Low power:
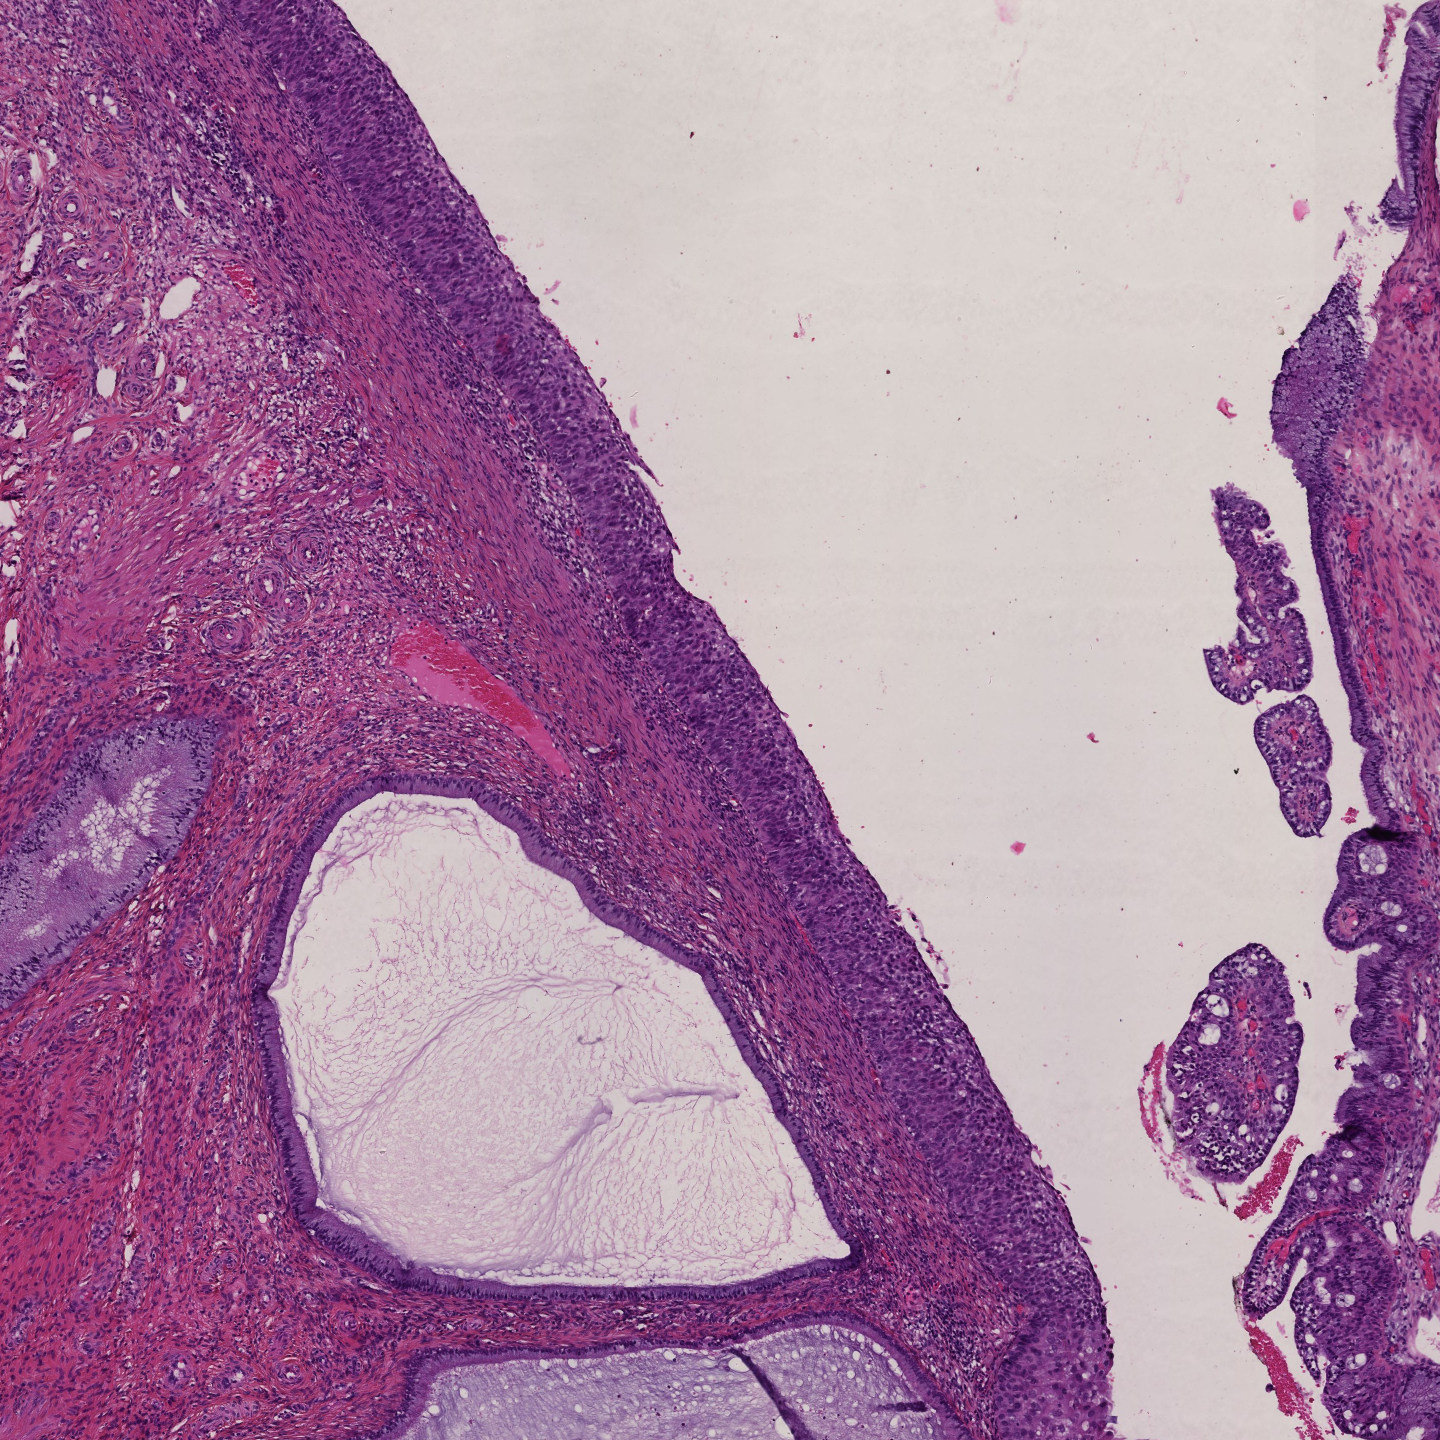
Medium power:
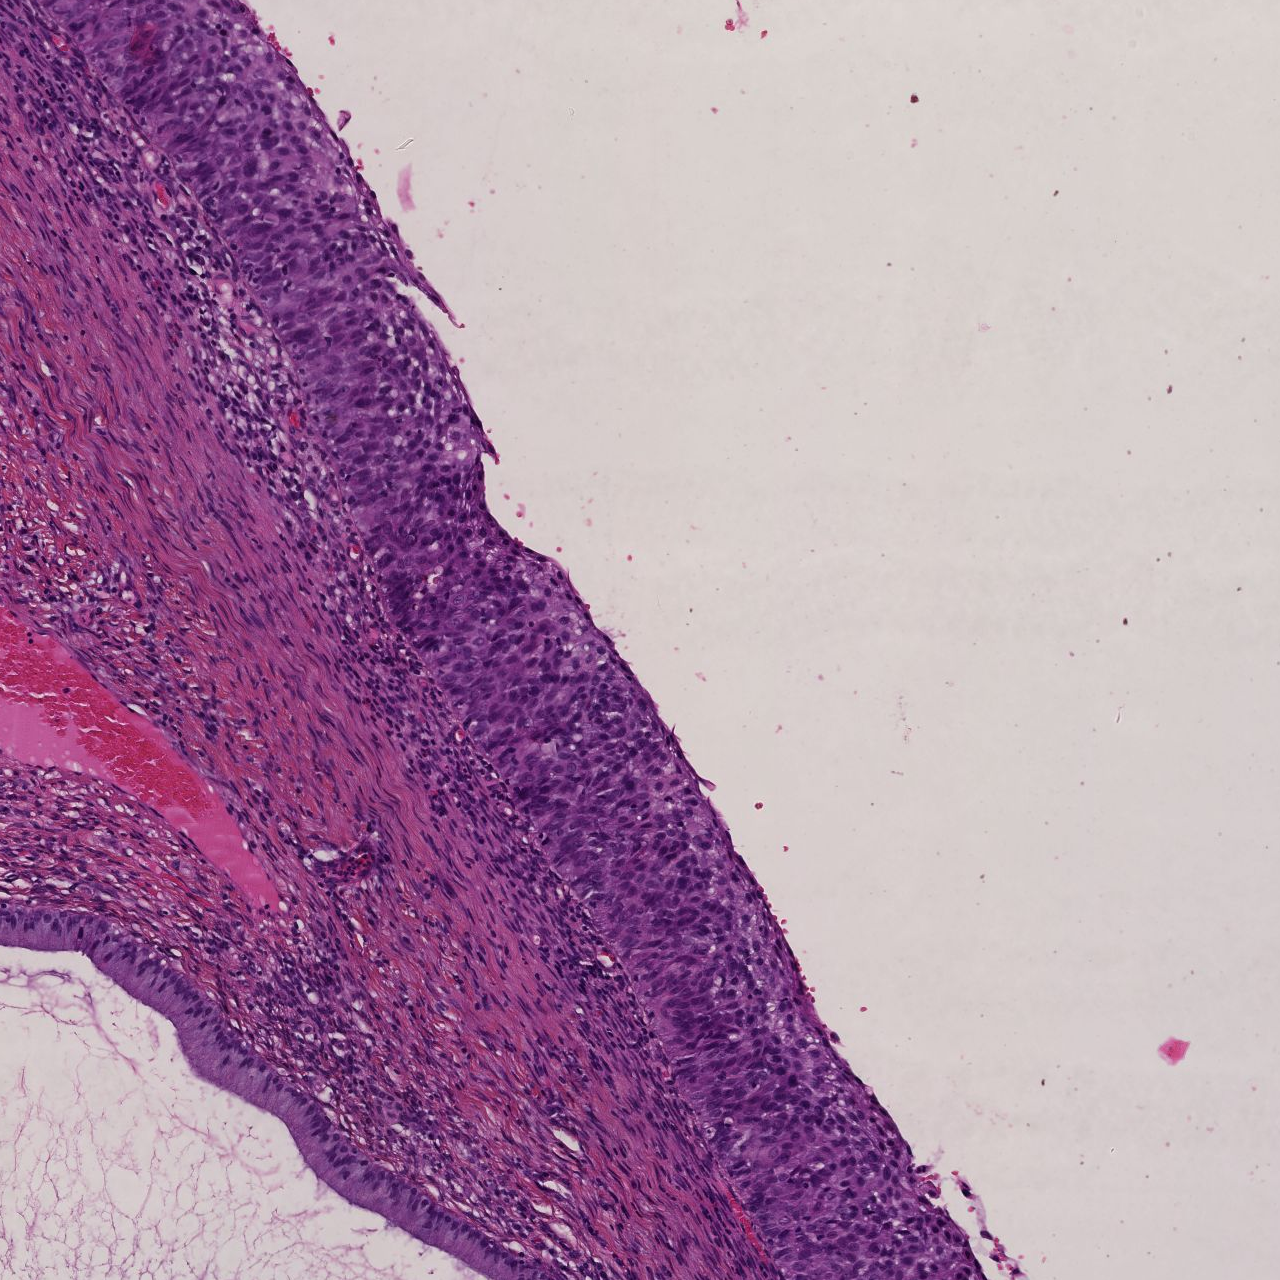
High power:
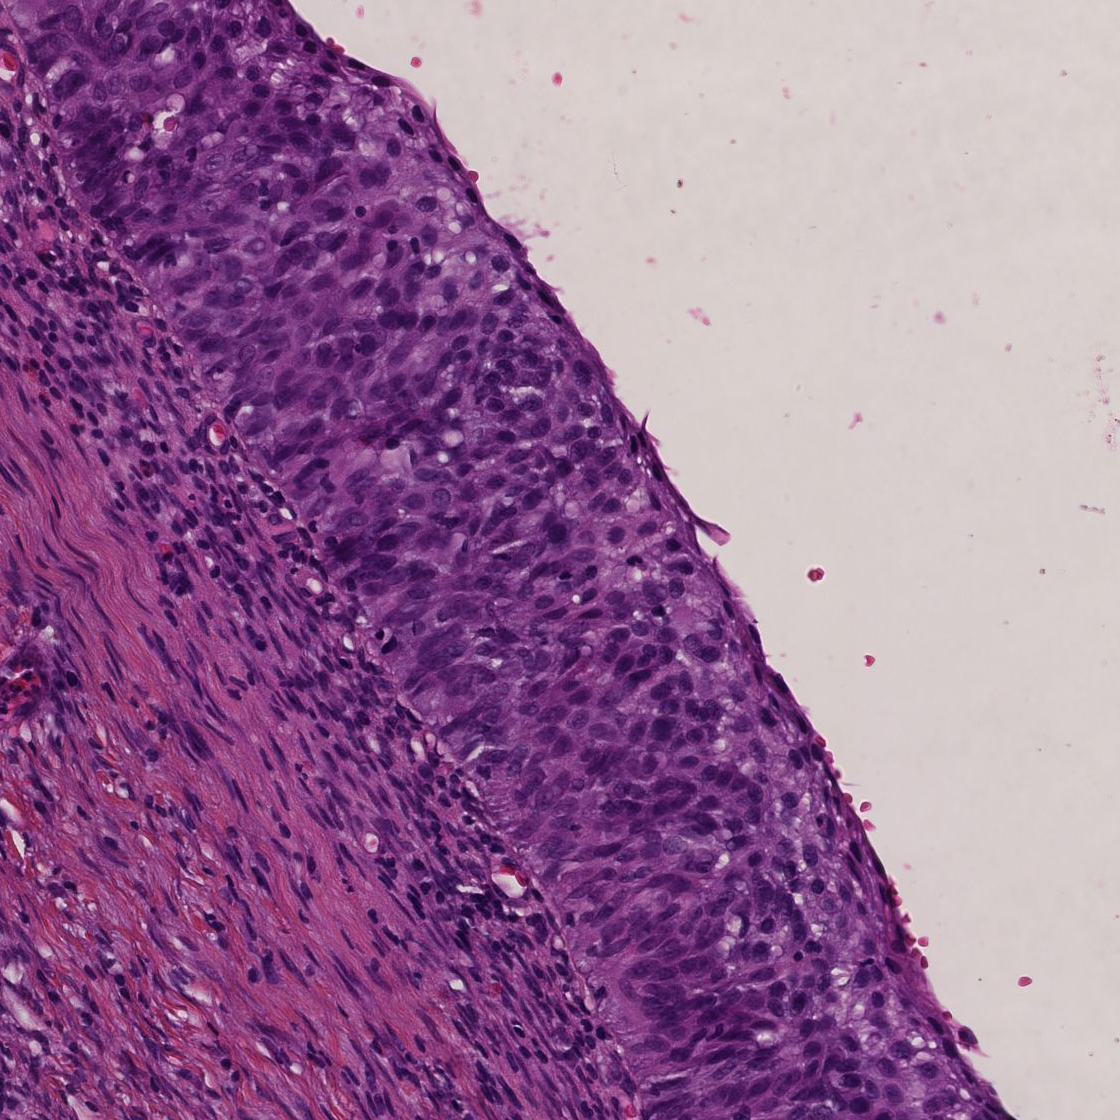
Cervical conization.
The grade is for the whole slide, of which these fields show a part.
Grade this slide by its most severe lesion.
Slide grade: high-grade squamous intraepithelial lesion.